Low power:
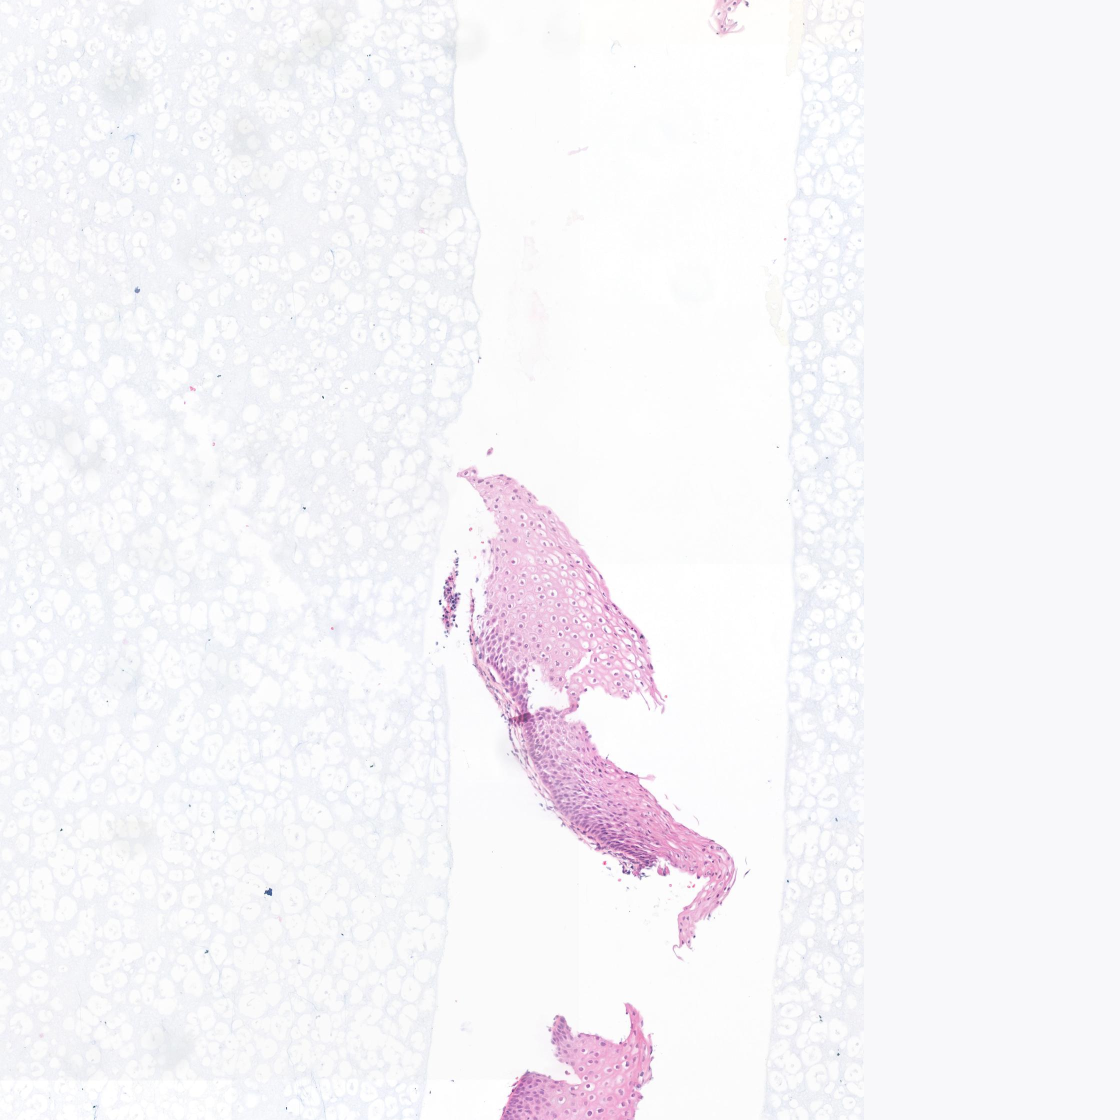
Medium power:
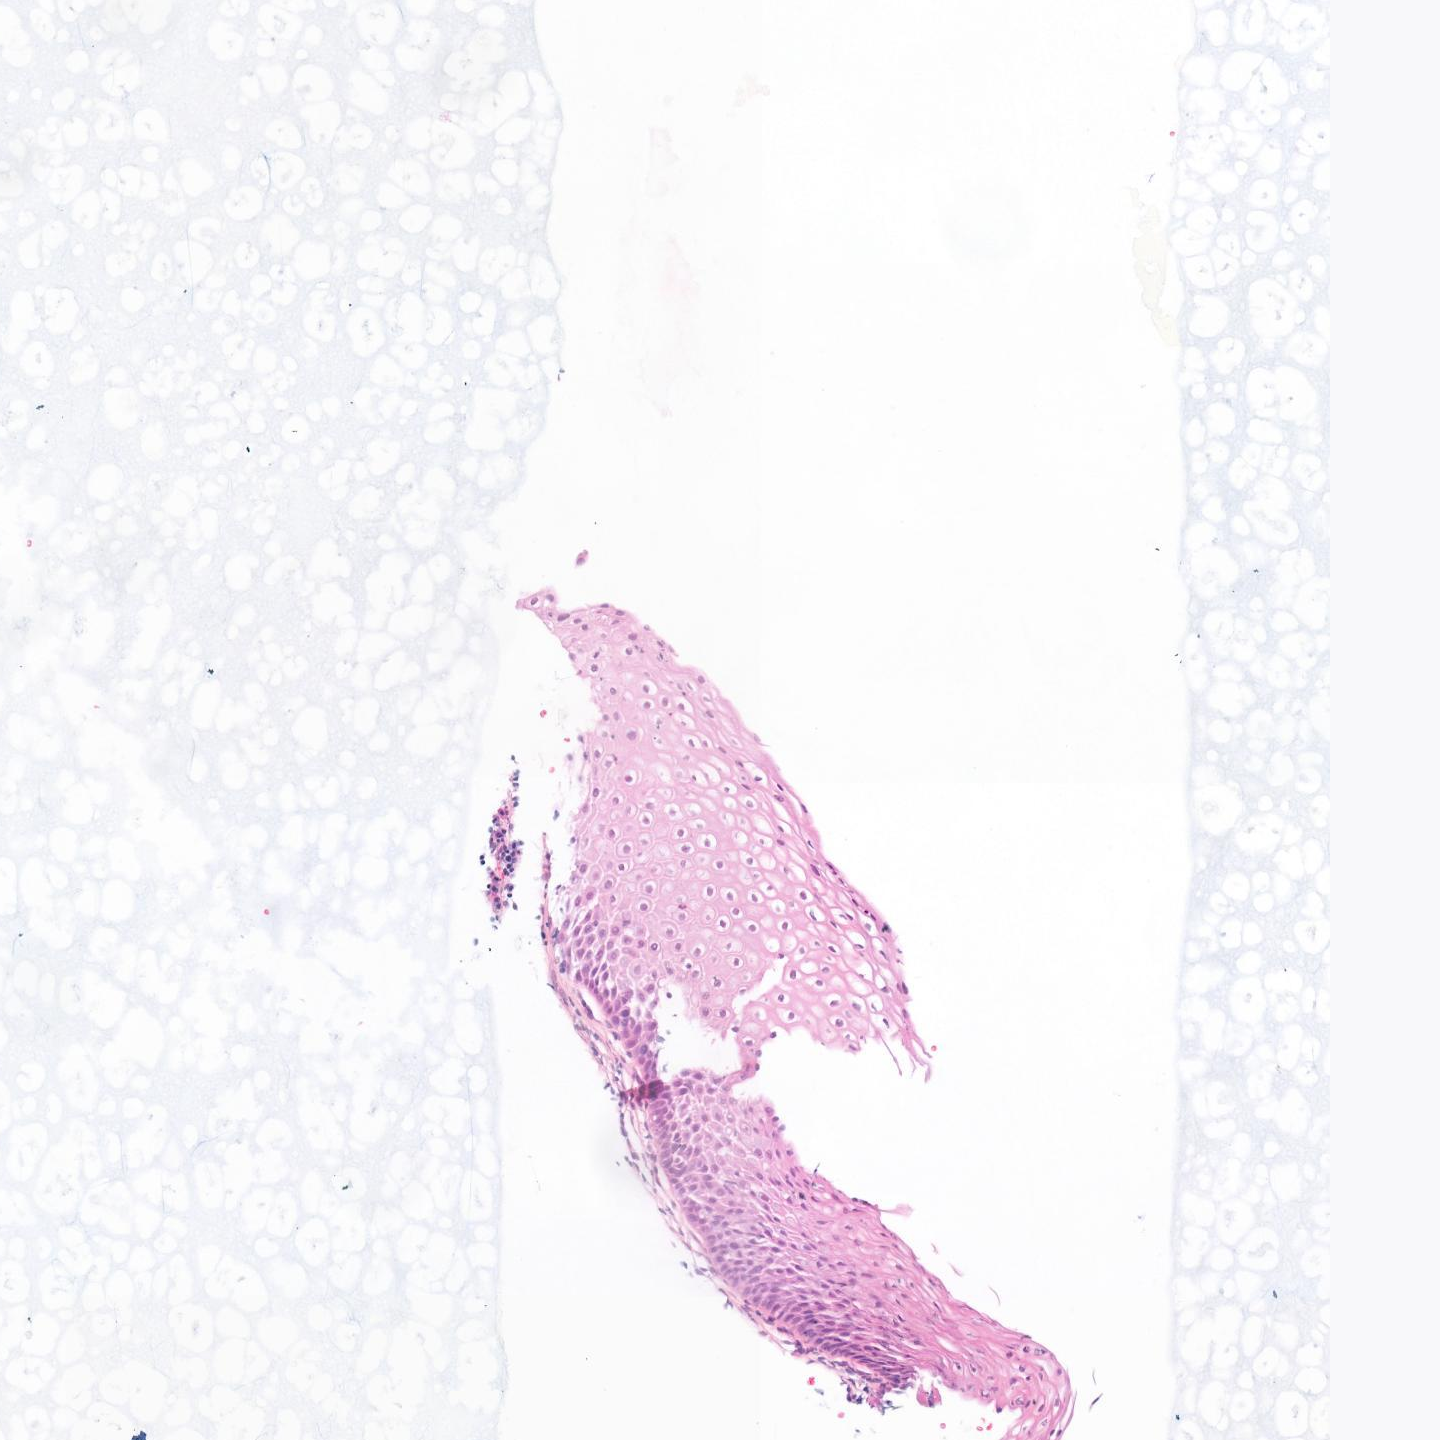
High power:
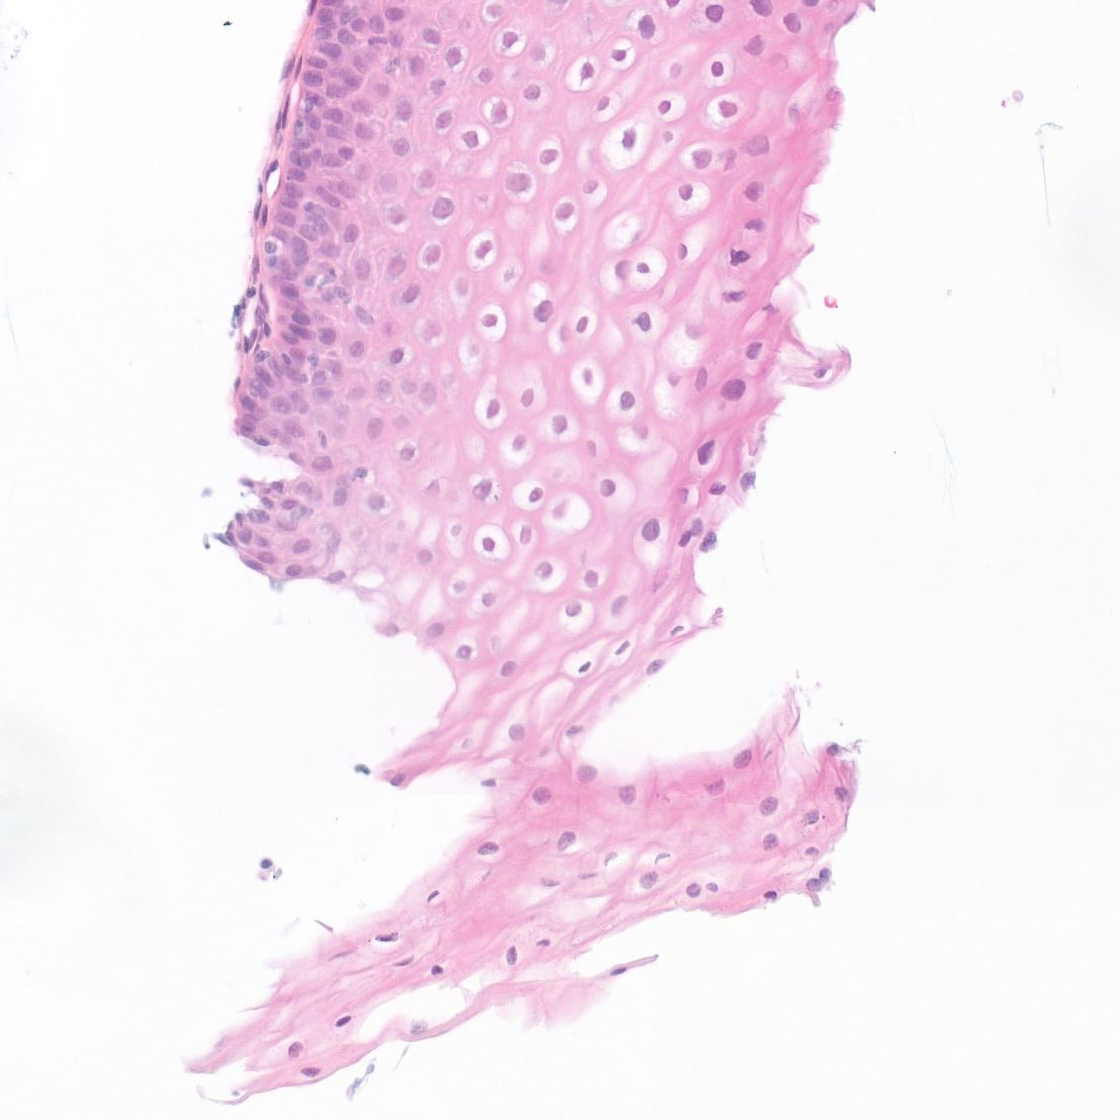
Biopsy of the uterine cervix.
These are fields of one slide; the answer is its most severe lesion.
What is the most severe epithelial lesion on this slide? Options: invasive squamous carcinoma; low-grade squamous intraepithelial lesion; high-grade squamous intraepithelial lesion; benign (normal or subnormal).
Low-grade squamous intraepithelial lesion.